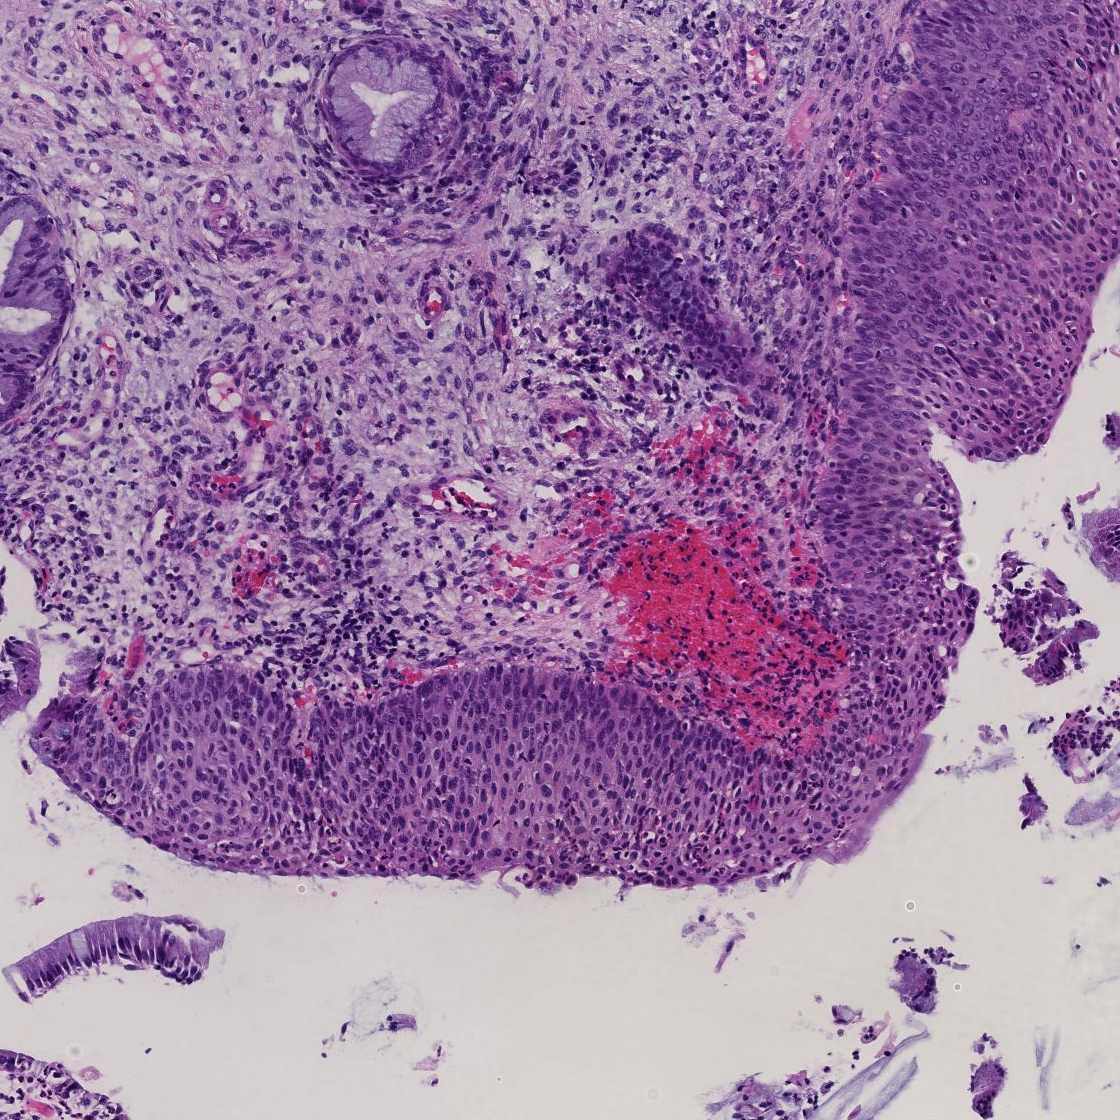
Biopsy of the uterine cervix.
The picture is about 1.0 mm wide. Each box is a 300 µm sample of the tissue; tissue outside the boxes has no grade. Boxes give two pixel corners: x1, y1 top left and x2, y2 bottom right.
High-grade squamous intraepithelial lesion: x1=681 y1=88 x2=1013 y2=419; x1=160 y1=546 x2=492 y2=877